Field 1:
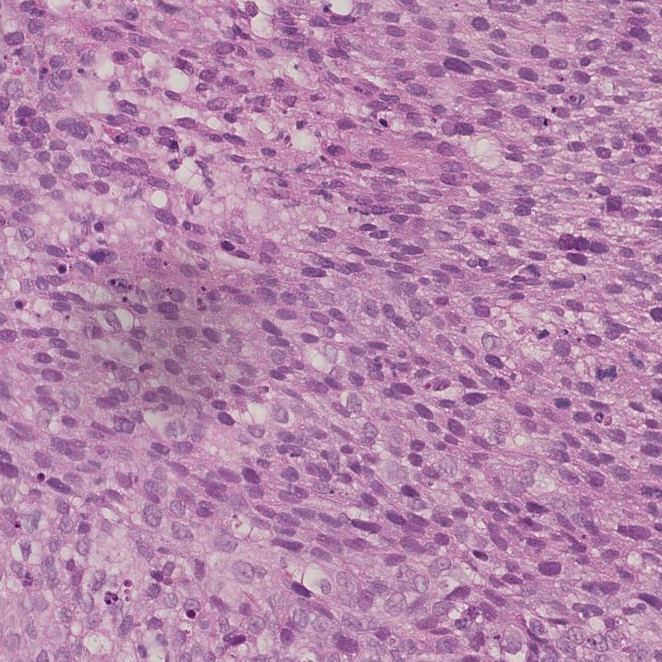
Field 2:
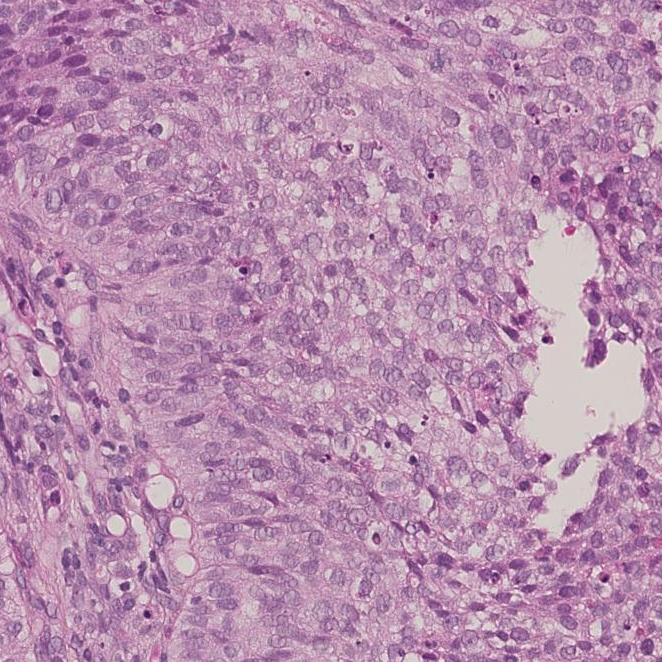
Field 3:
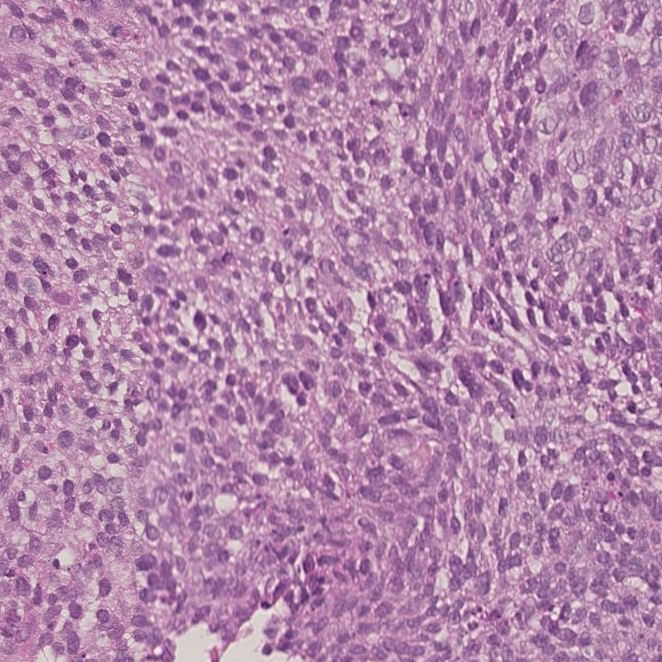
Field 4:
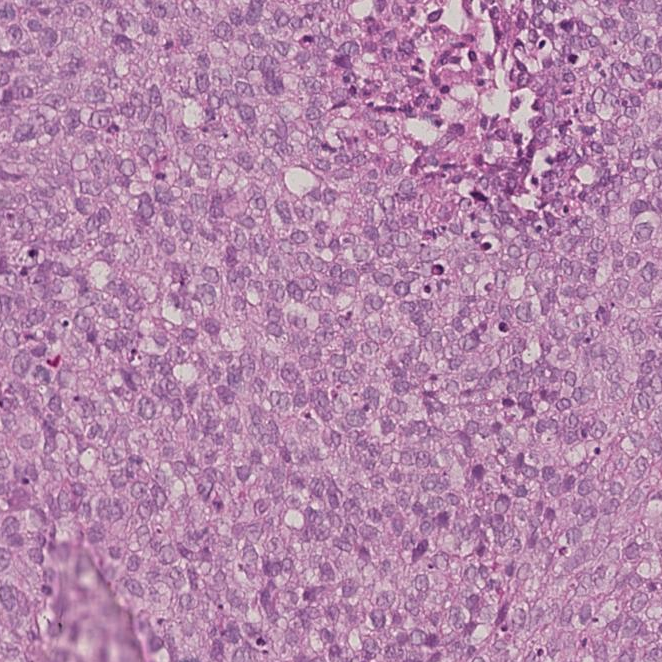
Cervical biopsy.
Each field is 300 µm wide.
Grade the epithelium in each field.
Field 1: invasive cancer (squamous carcinoma).
Field 2: invasive cancer (squamous carcinoma).
Field 3: invasive cancer (squamous carcinoma).
Field 4: invasive cancer (squamous carcinoma).